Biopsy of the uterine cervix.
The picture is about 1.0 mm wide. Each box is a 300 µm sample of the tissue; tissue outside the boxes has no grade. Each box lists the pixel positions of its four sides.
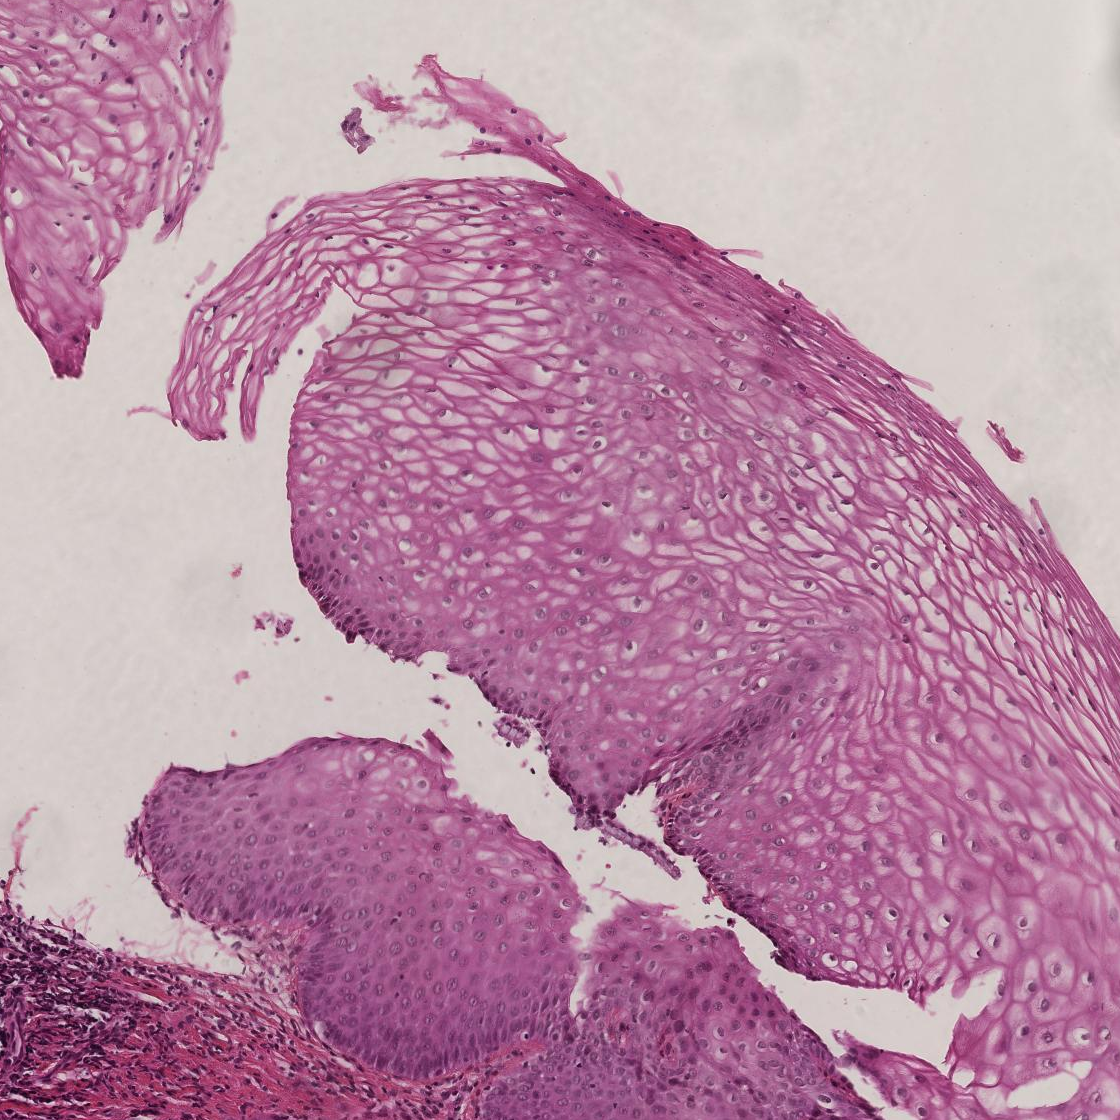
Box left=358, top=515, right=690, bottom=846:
Benign.